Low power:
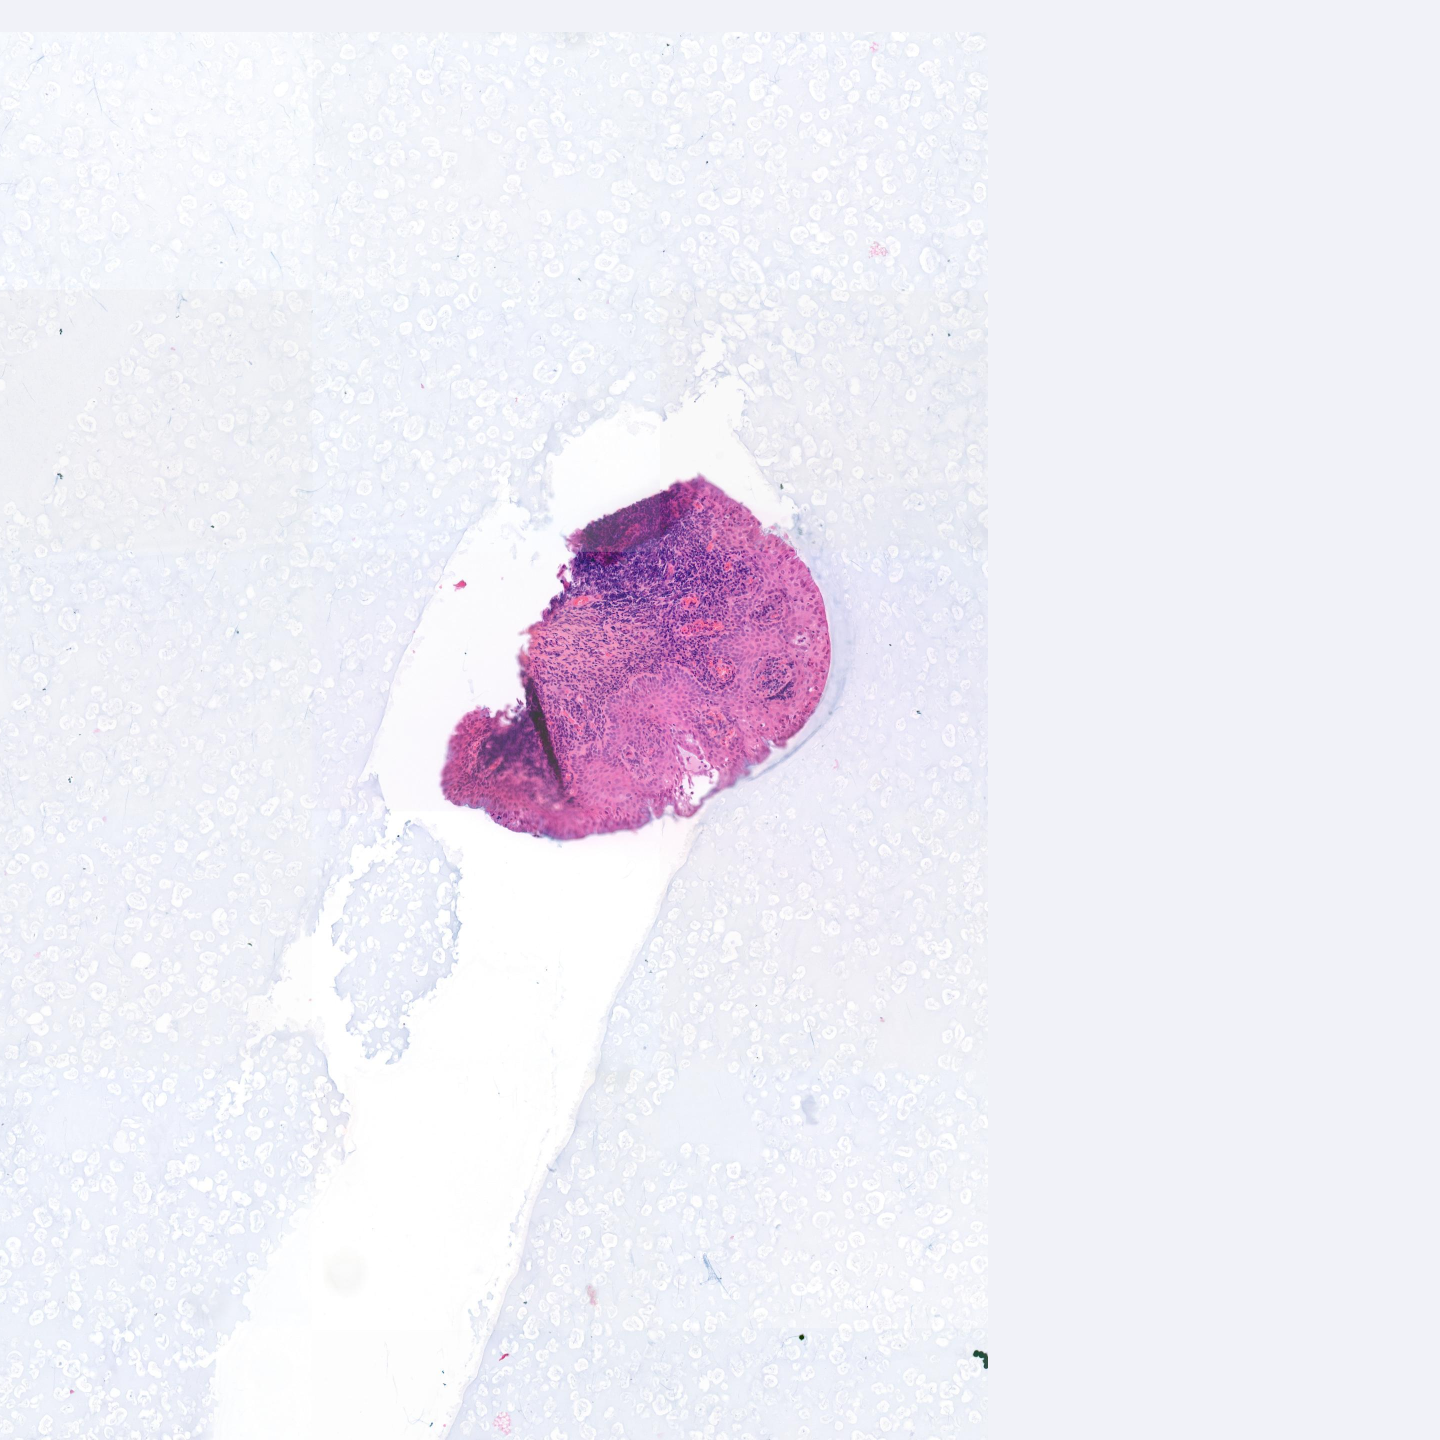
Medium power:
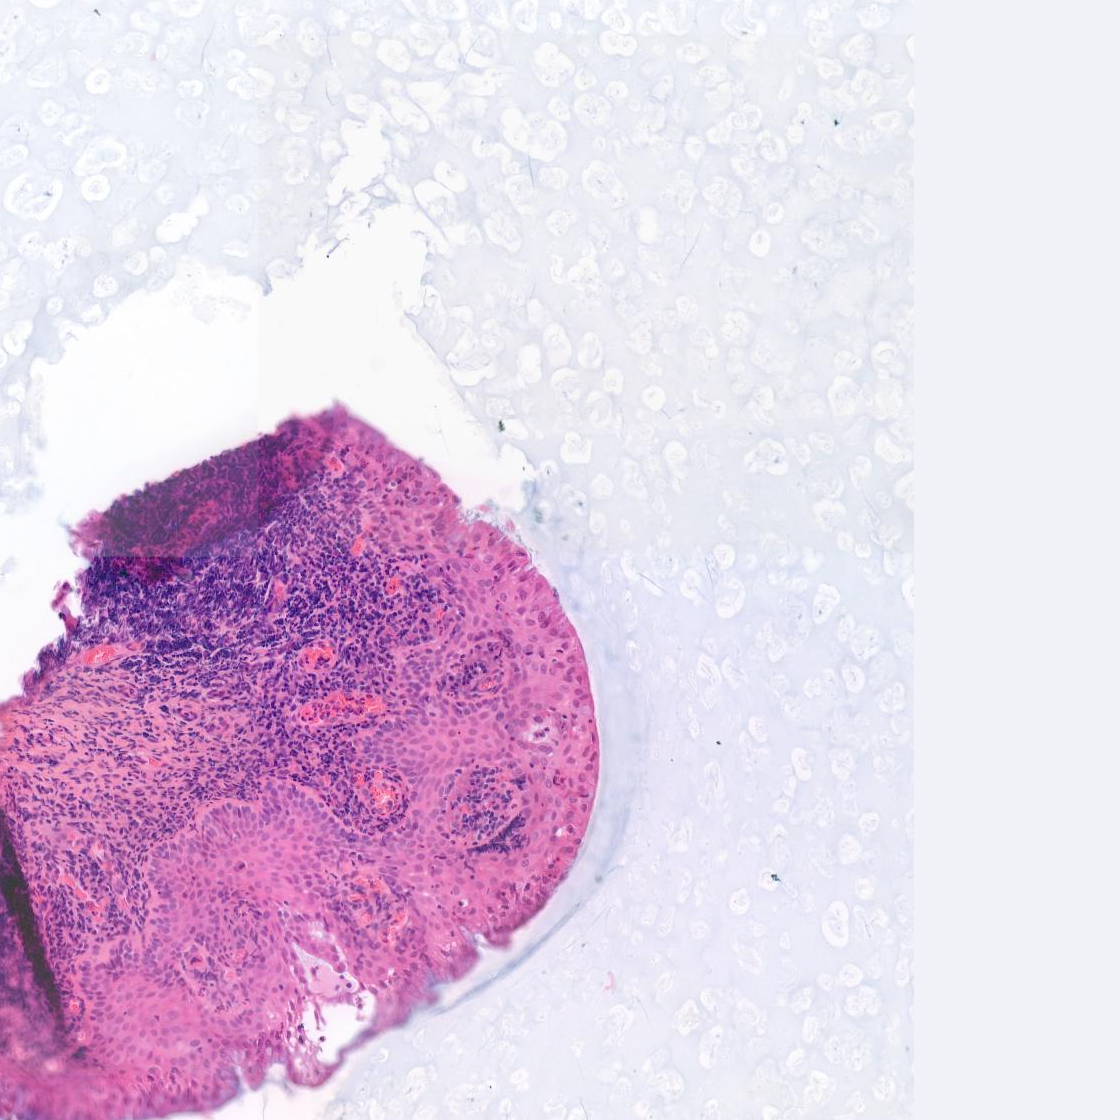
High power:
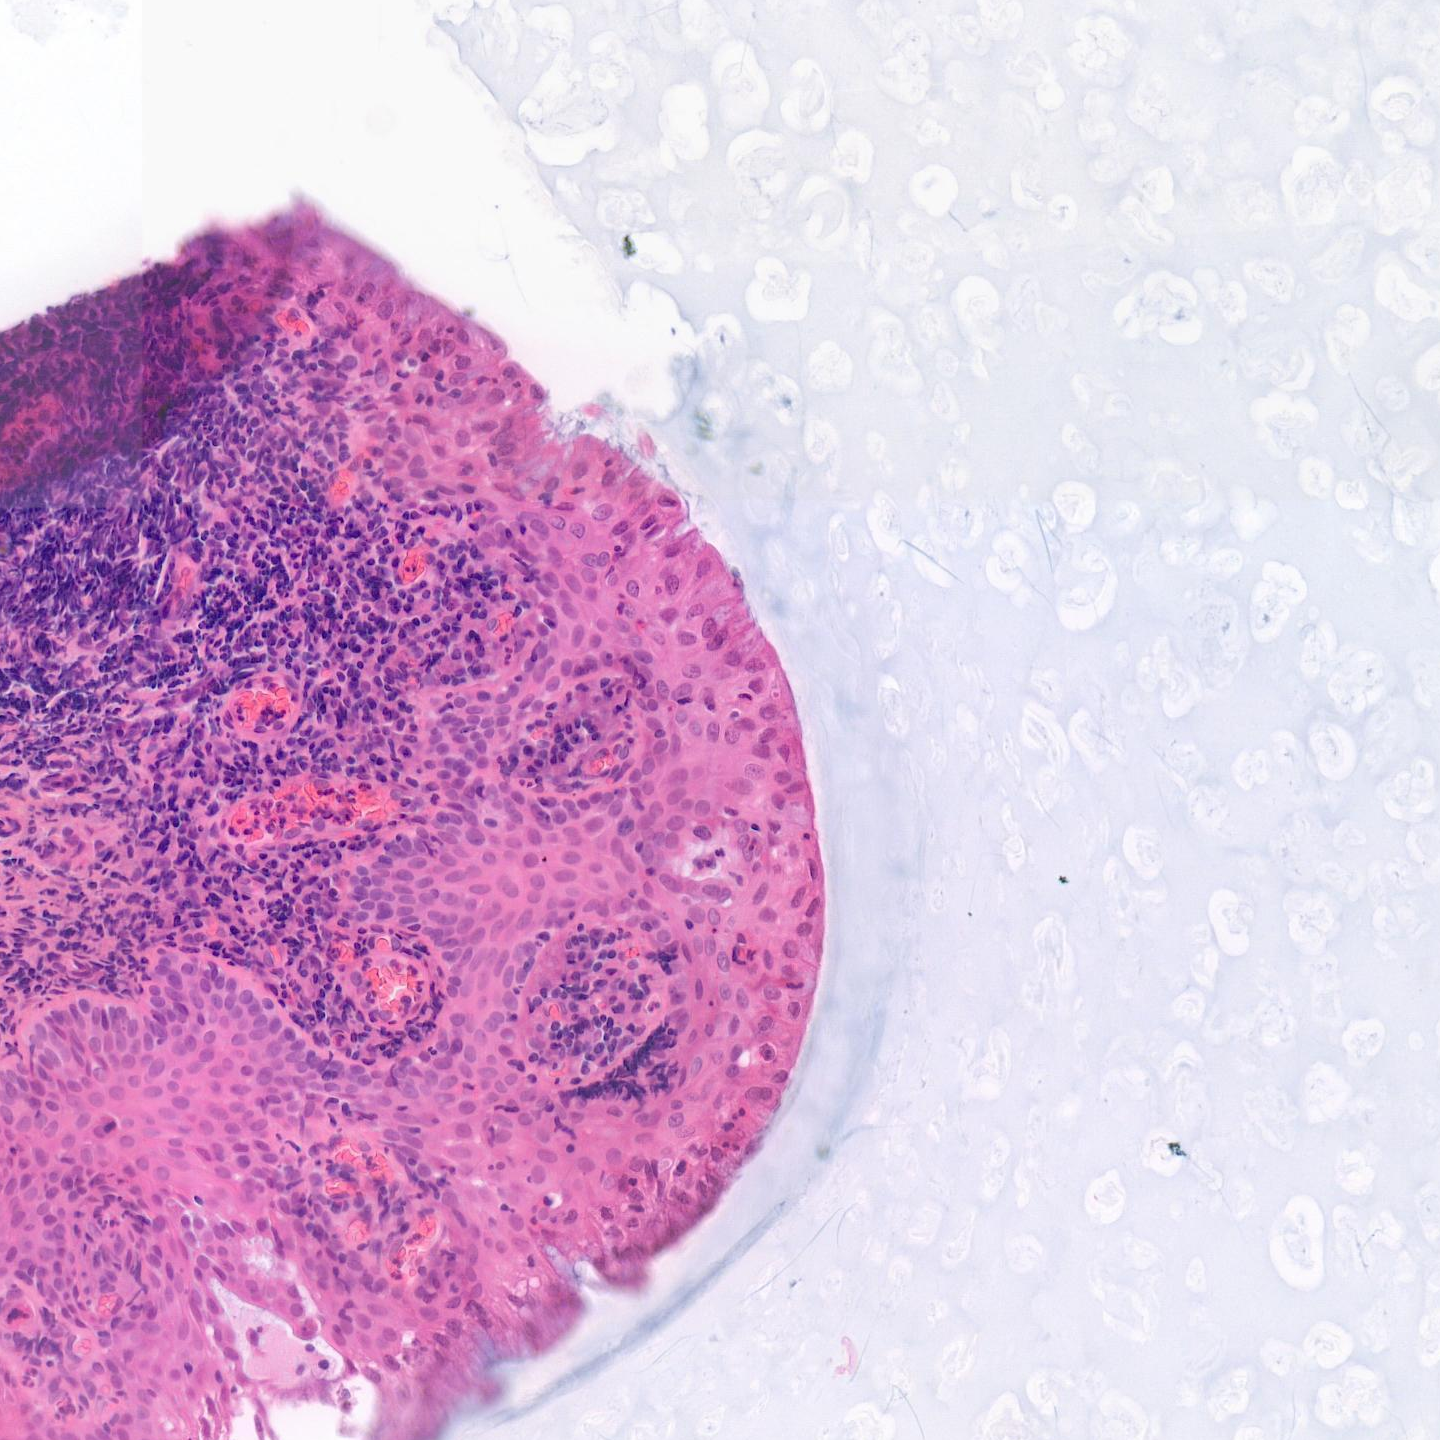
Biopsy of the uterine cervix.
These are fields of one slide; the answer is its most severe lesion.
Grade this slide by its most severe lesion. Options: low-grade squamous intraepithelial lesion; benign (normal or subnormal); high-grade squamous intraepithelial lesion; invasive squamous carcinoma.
Benign (normal or subnormal).